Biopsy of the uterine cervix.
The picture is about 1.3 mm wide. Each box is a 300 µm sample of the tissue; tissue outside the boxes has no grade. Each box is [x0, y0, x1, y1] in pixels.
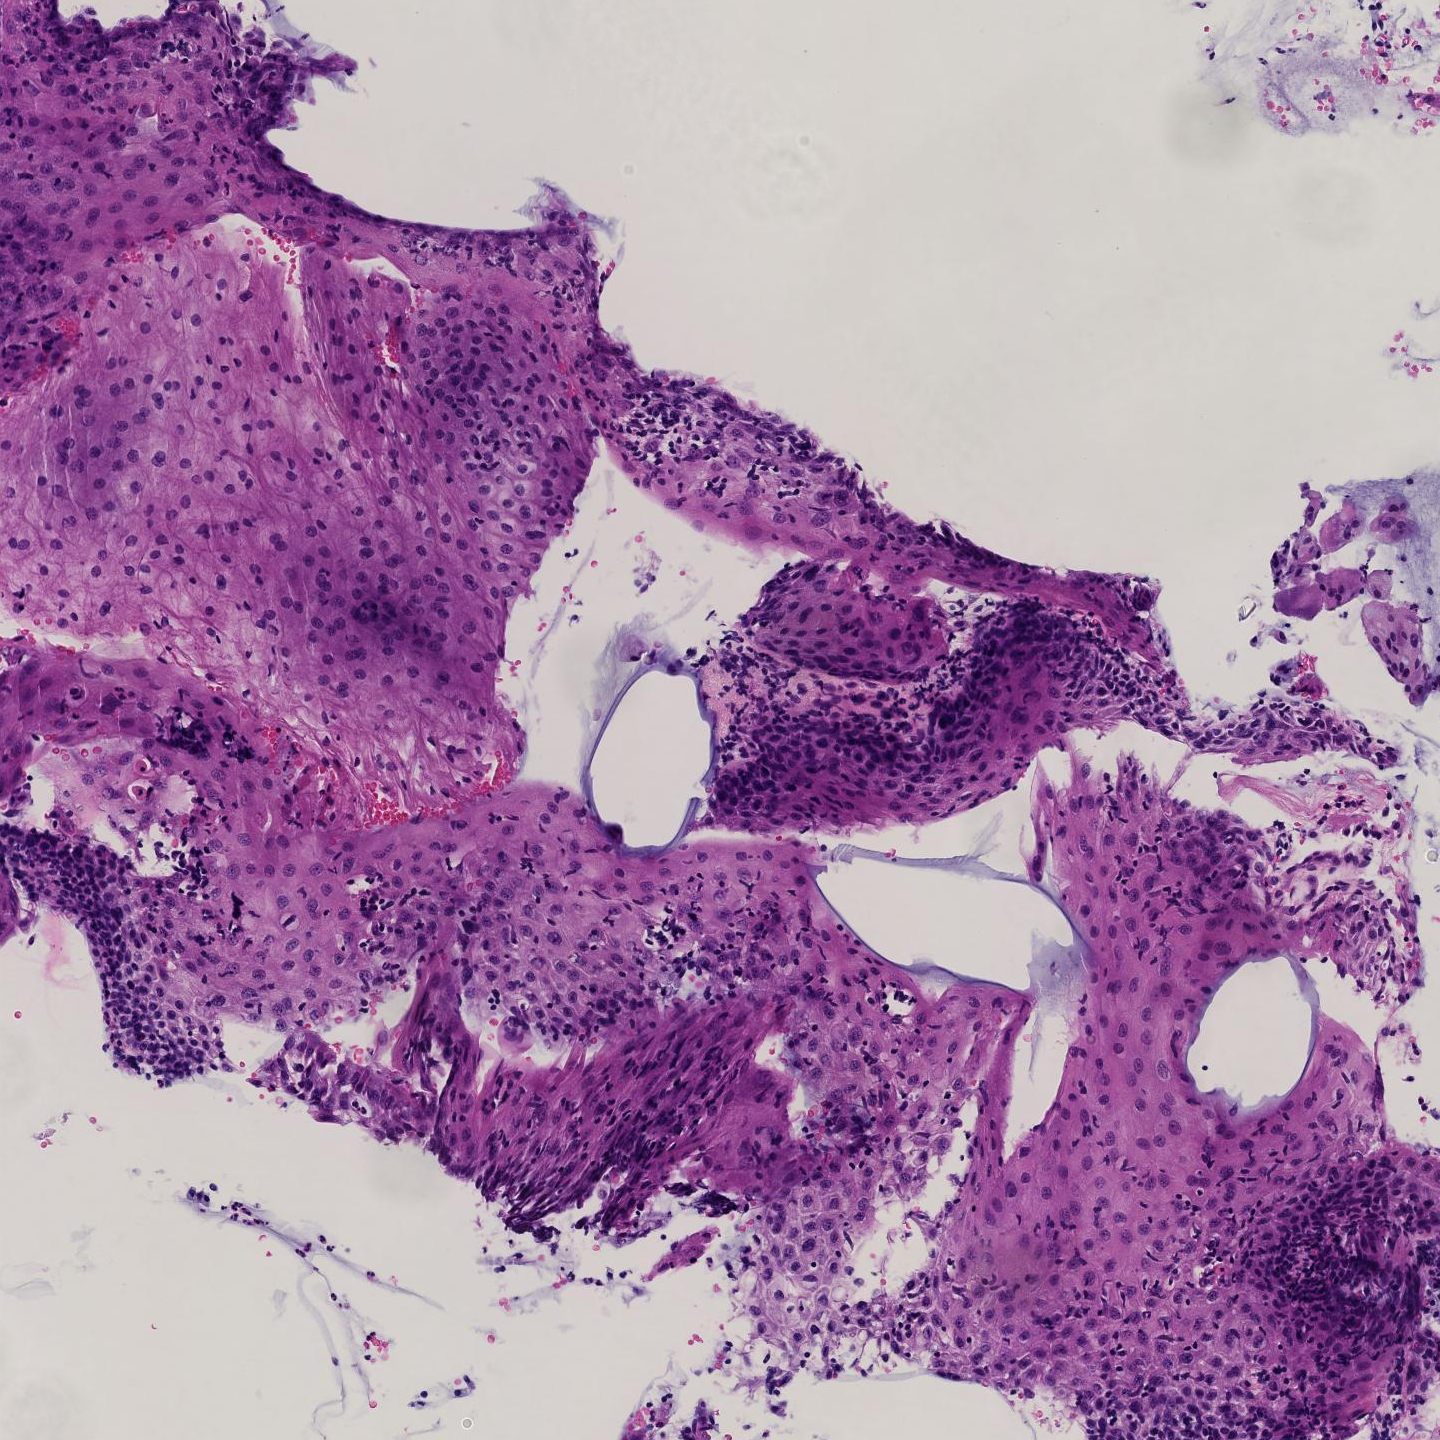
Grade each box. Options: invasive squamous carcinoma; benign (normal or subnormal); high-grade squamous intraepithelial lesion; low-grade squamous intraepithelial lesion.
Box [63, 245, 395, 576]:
Benign (normal or subnormal).
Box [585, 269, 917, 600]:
Benign (normal or subnormal).
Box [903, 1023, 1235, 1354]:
Benign (normal or subnormal).
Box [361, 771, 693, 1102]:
Benign (normal or subnormal).
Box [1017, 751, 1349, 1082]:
Benign (normal or subnormal).